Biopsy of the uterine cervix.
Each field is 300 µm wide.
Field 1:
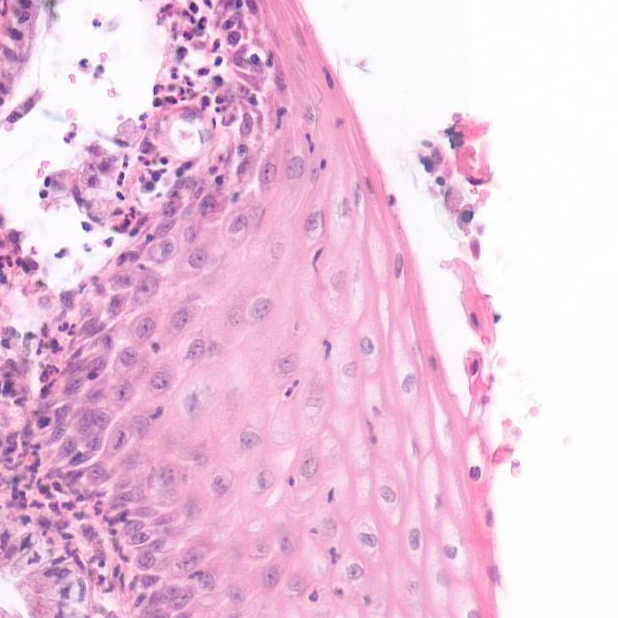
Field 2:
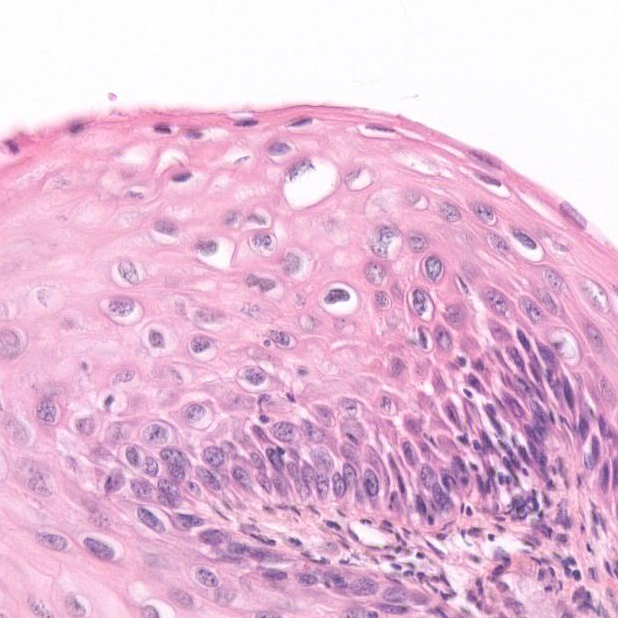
Field 1: benign (normal or subnormal).
Field 2: benign (normal or subnormal).